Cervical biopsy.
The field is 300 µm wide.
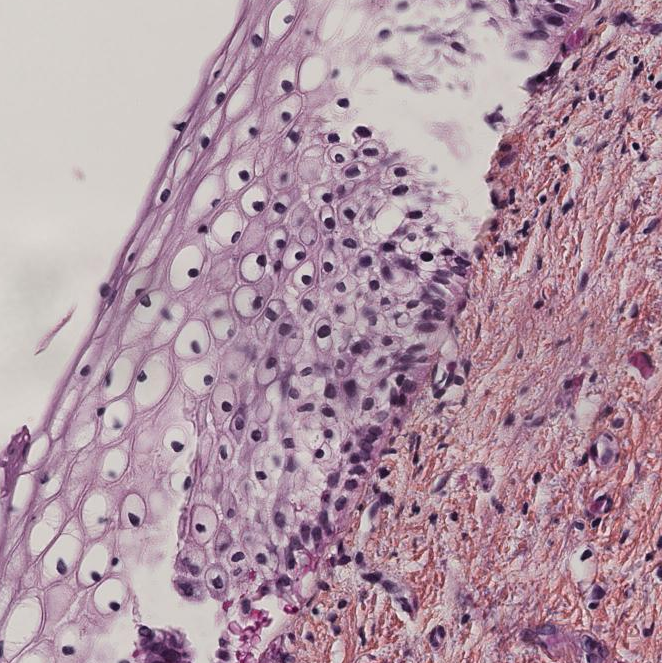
Benign (normal or subnormal).